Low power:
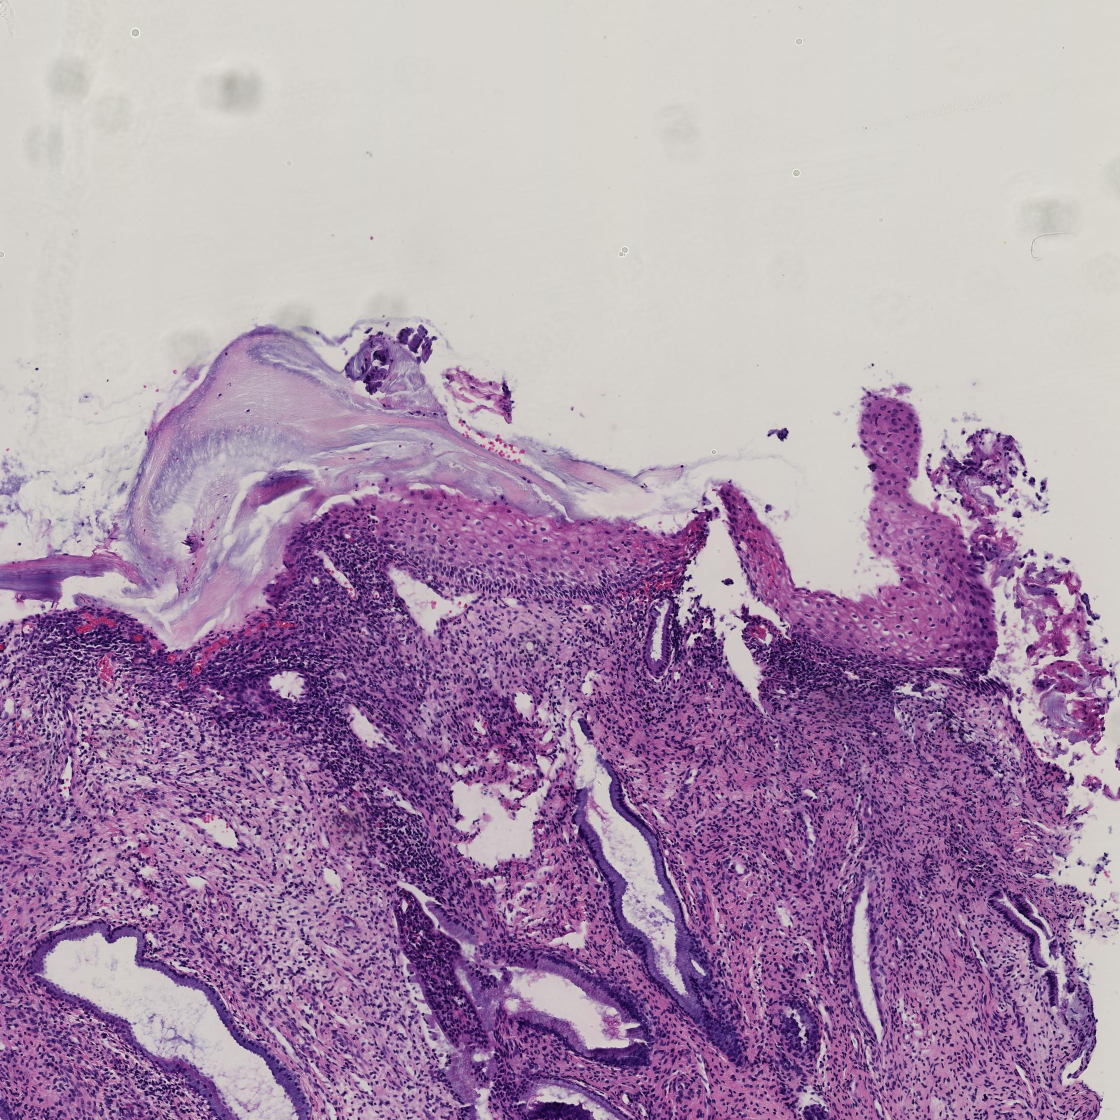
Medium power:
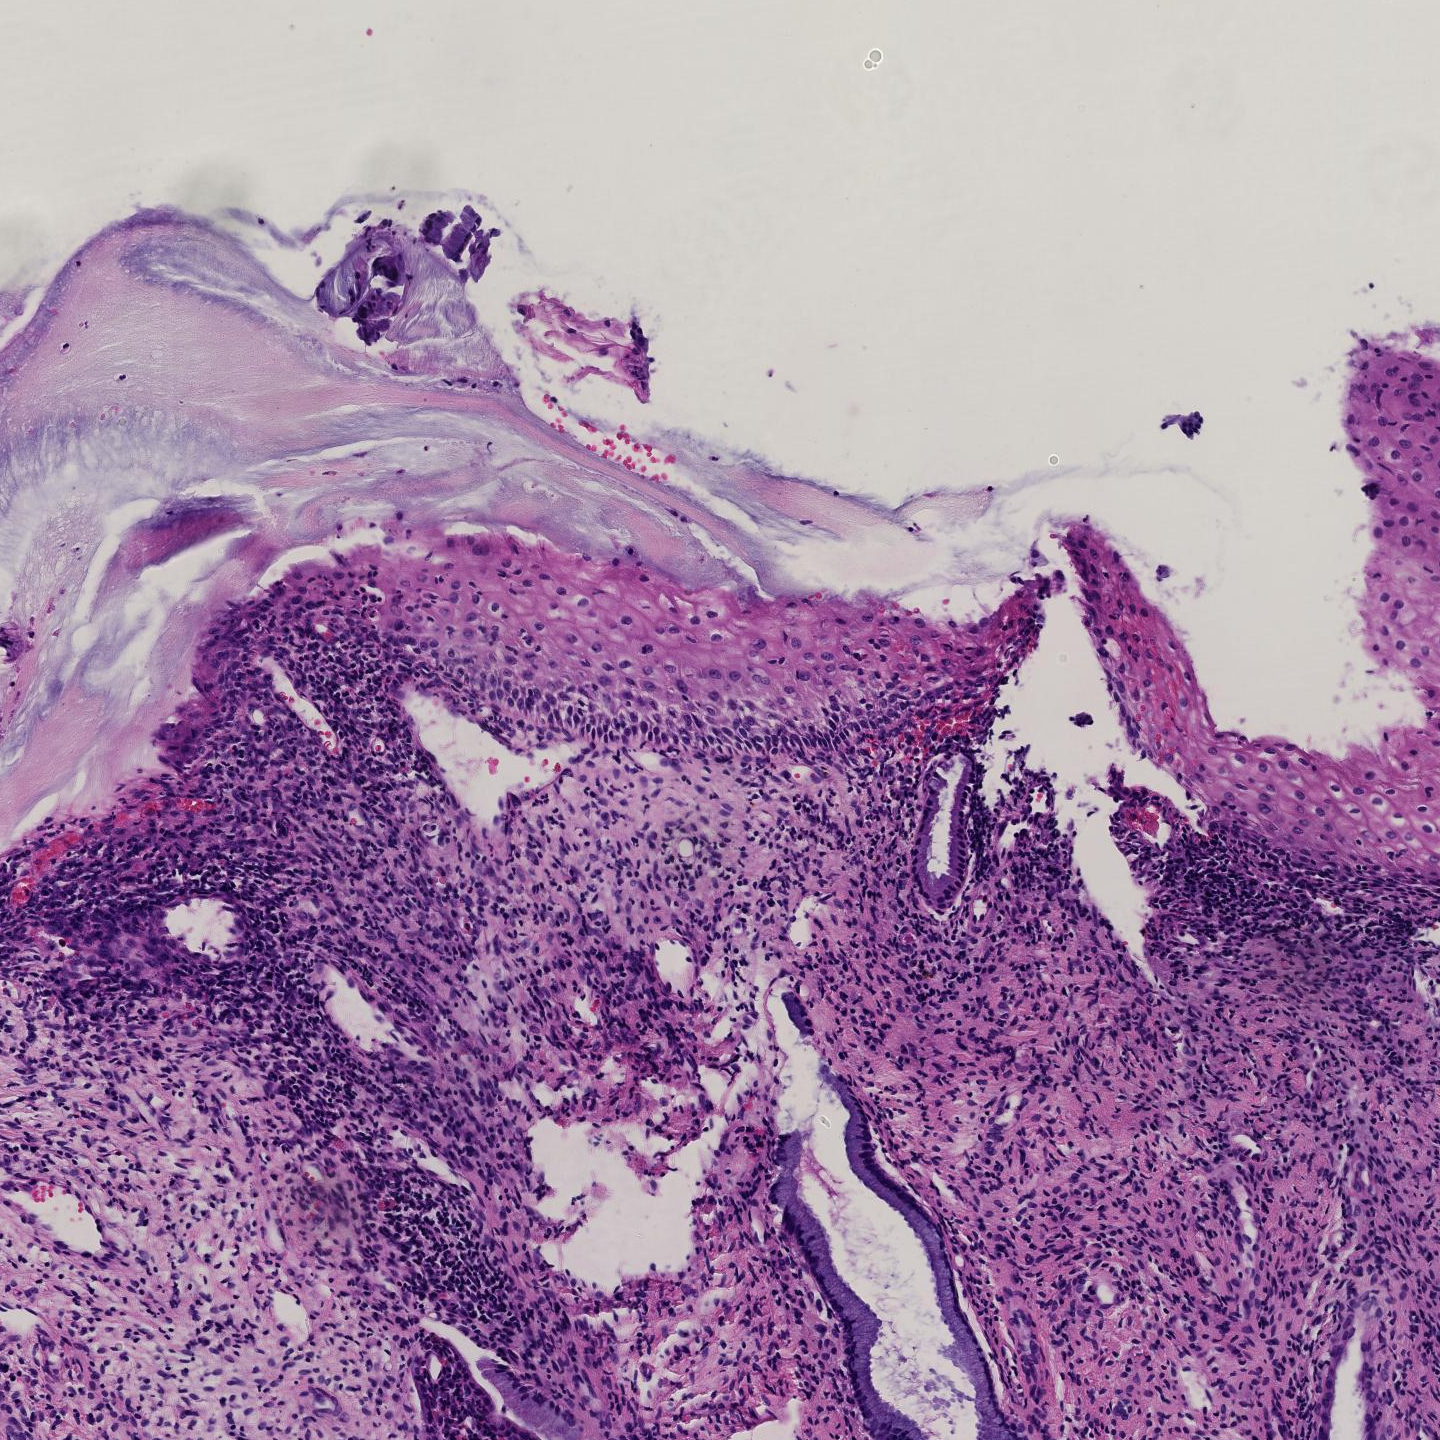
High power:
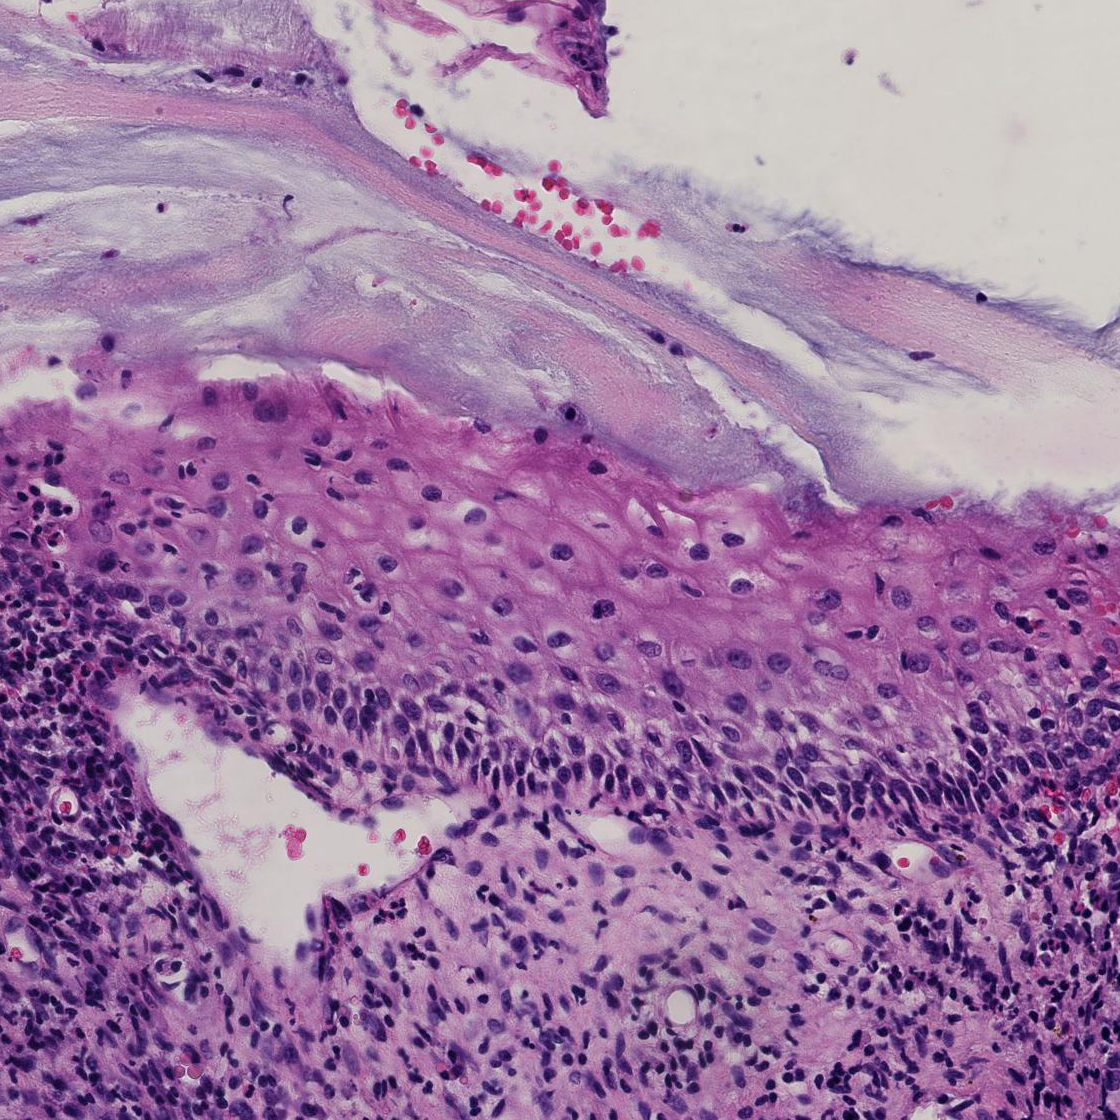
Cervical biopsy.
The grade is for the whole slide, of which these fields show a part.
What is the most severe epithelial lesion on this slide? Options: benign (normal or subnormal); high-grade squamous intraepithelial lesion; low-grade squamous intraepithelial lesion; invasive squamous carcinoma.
Low-grade squamous intraepithelial lesion.